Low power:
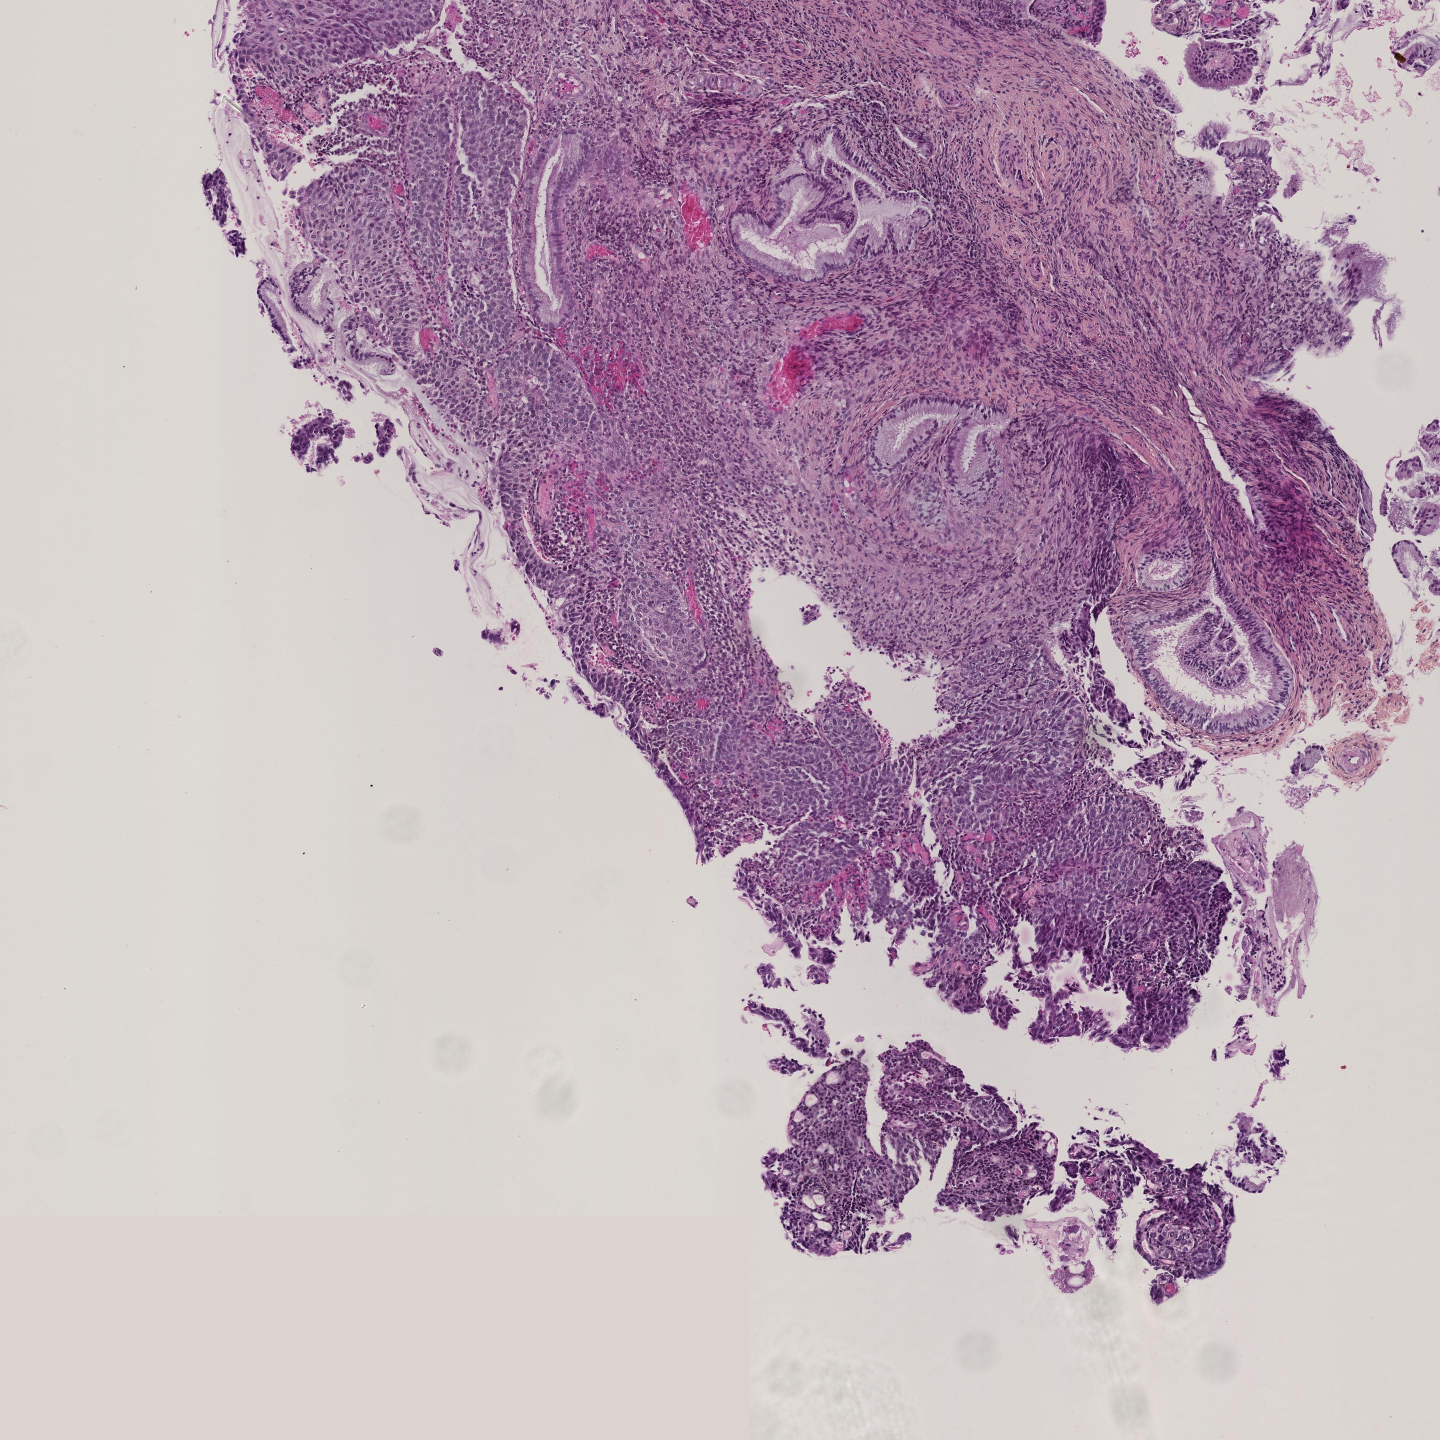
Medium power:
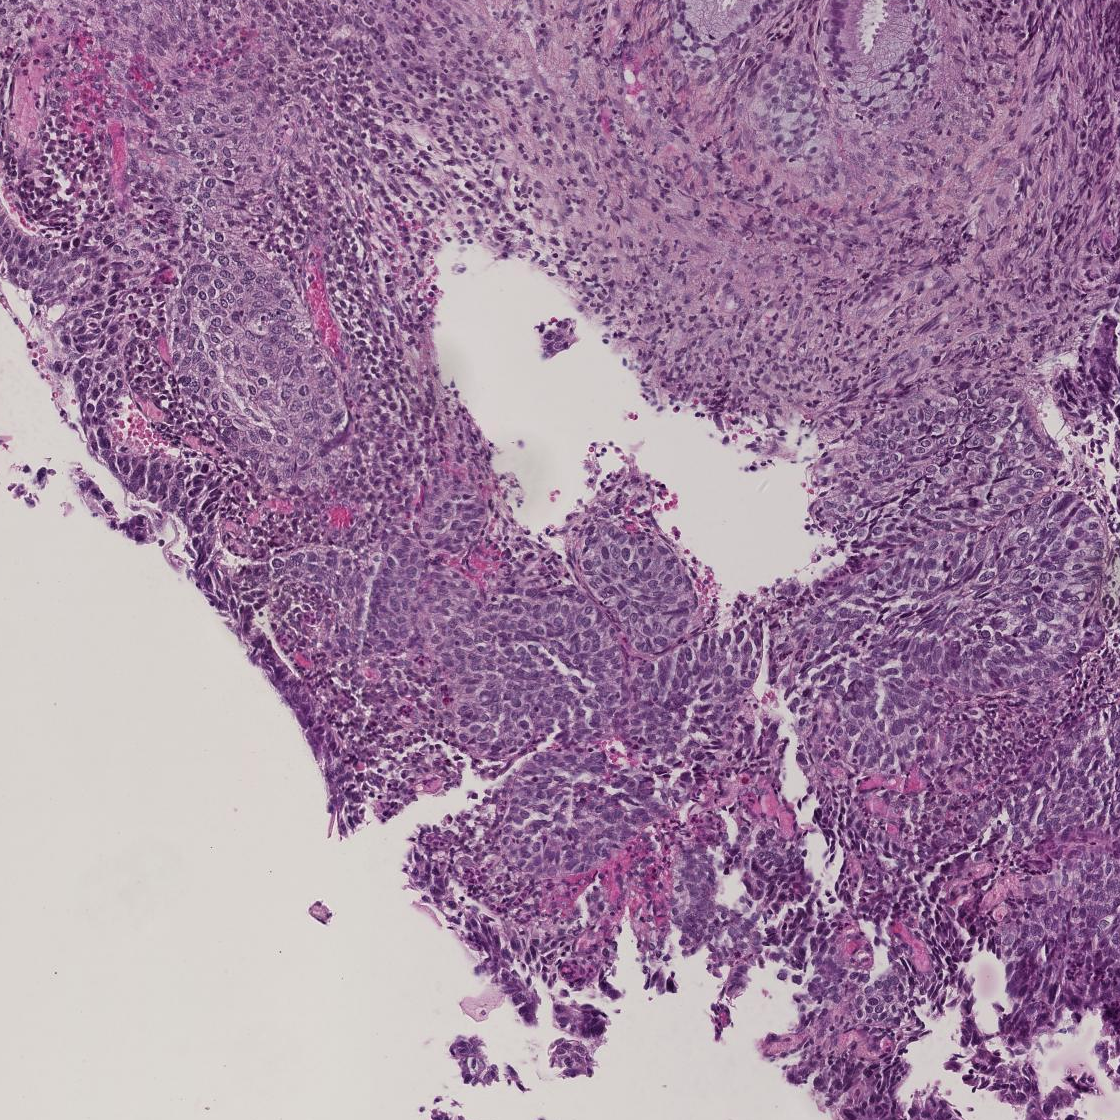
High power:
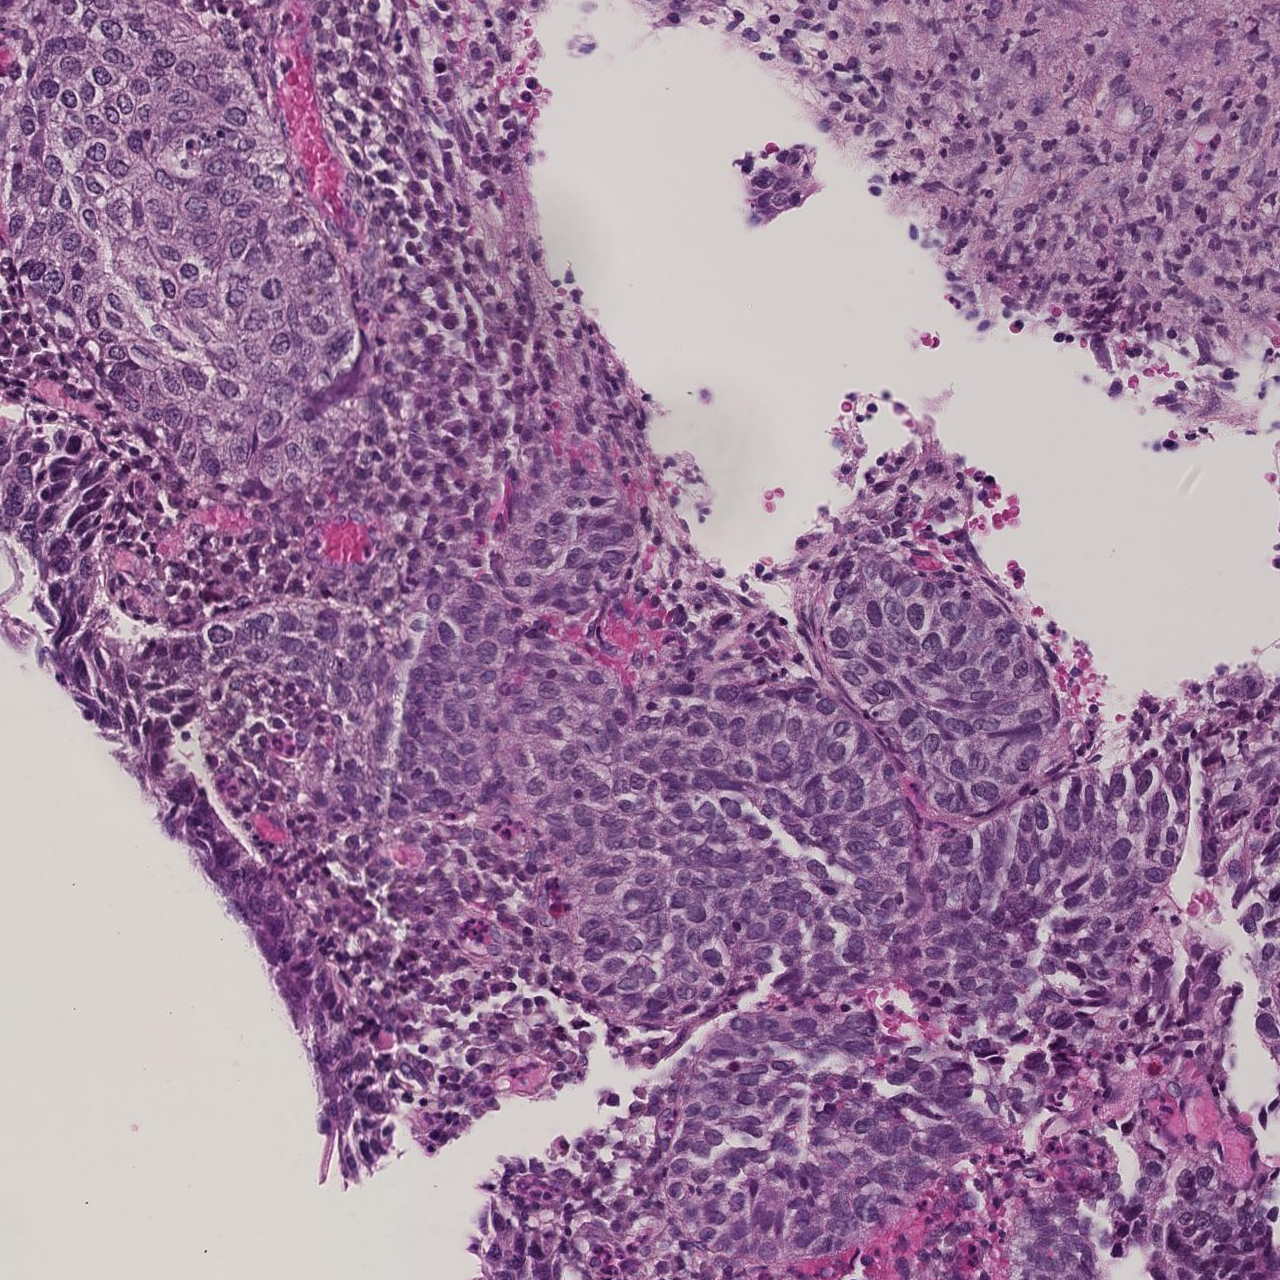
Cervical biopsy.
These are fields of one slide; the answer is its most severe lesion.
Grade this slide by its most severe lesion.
HSIL (high-grade squamous intraepithelial lesion).